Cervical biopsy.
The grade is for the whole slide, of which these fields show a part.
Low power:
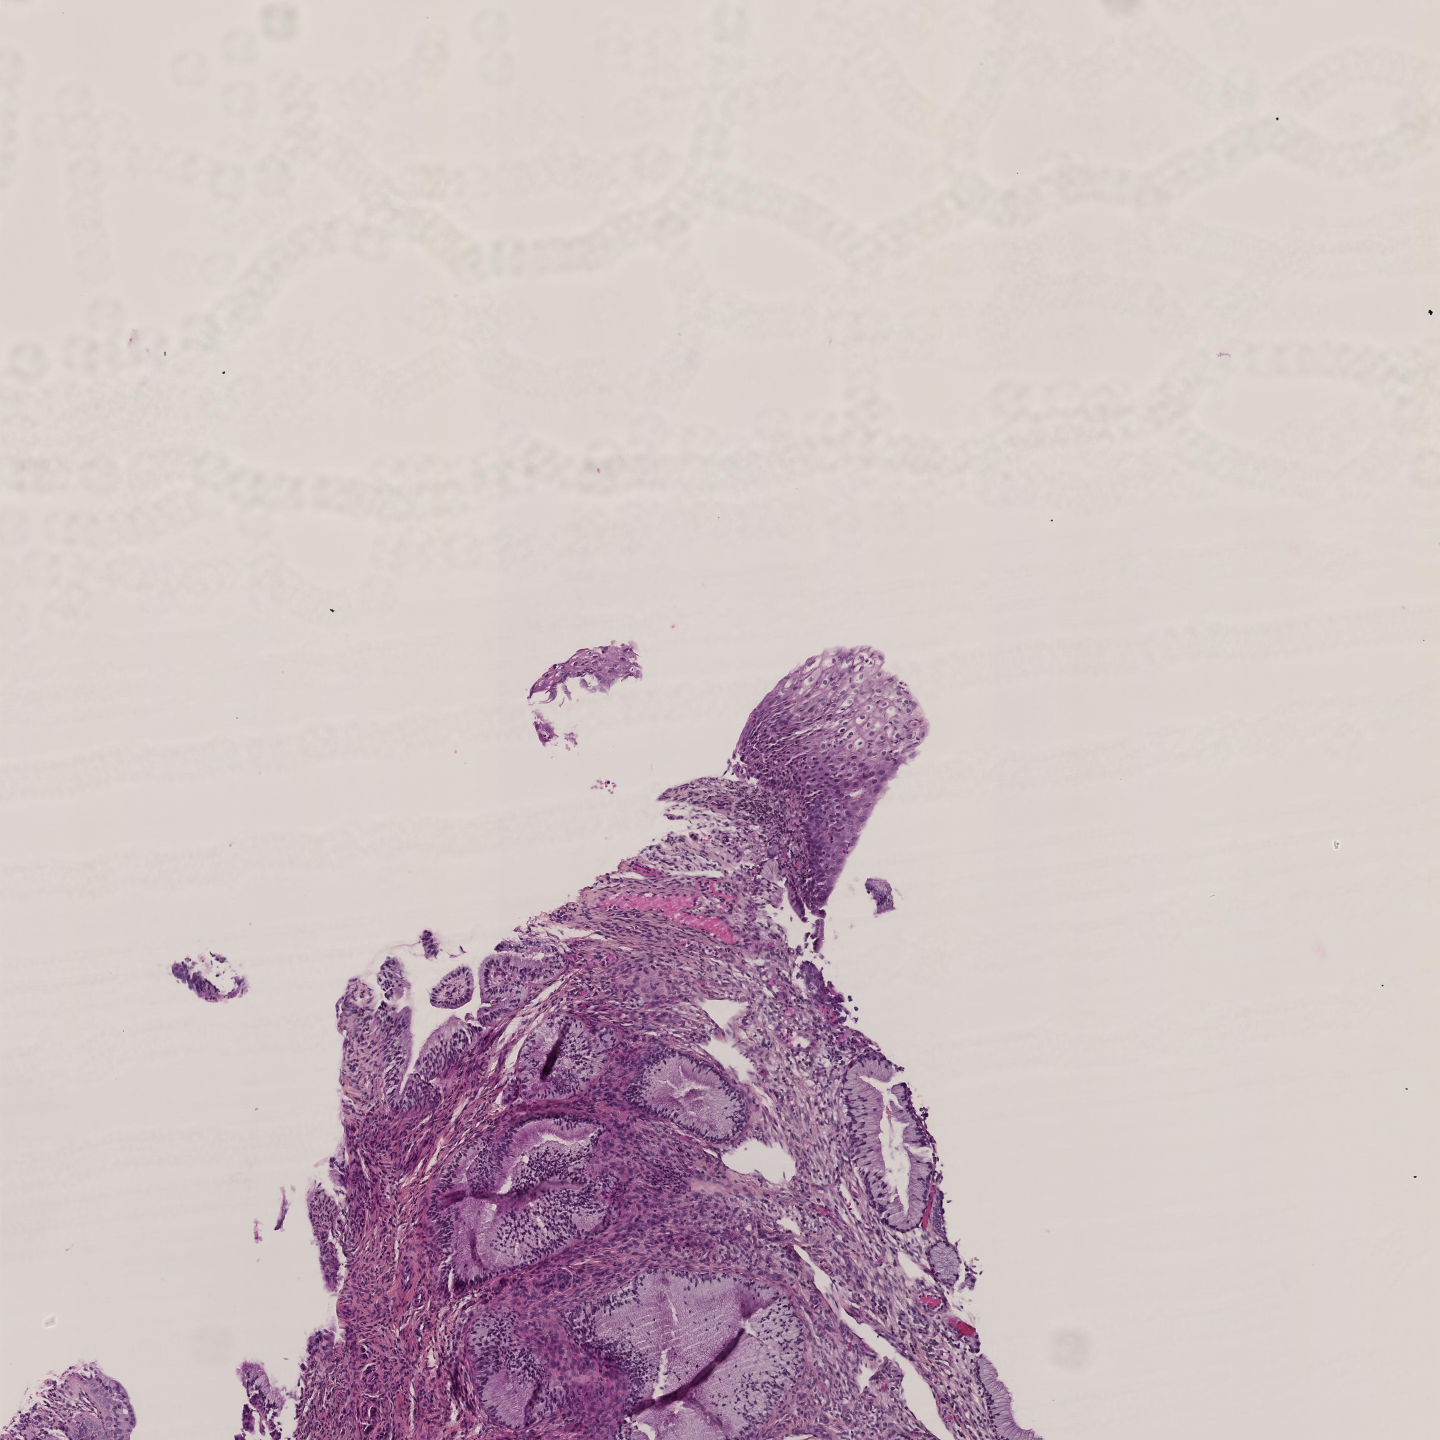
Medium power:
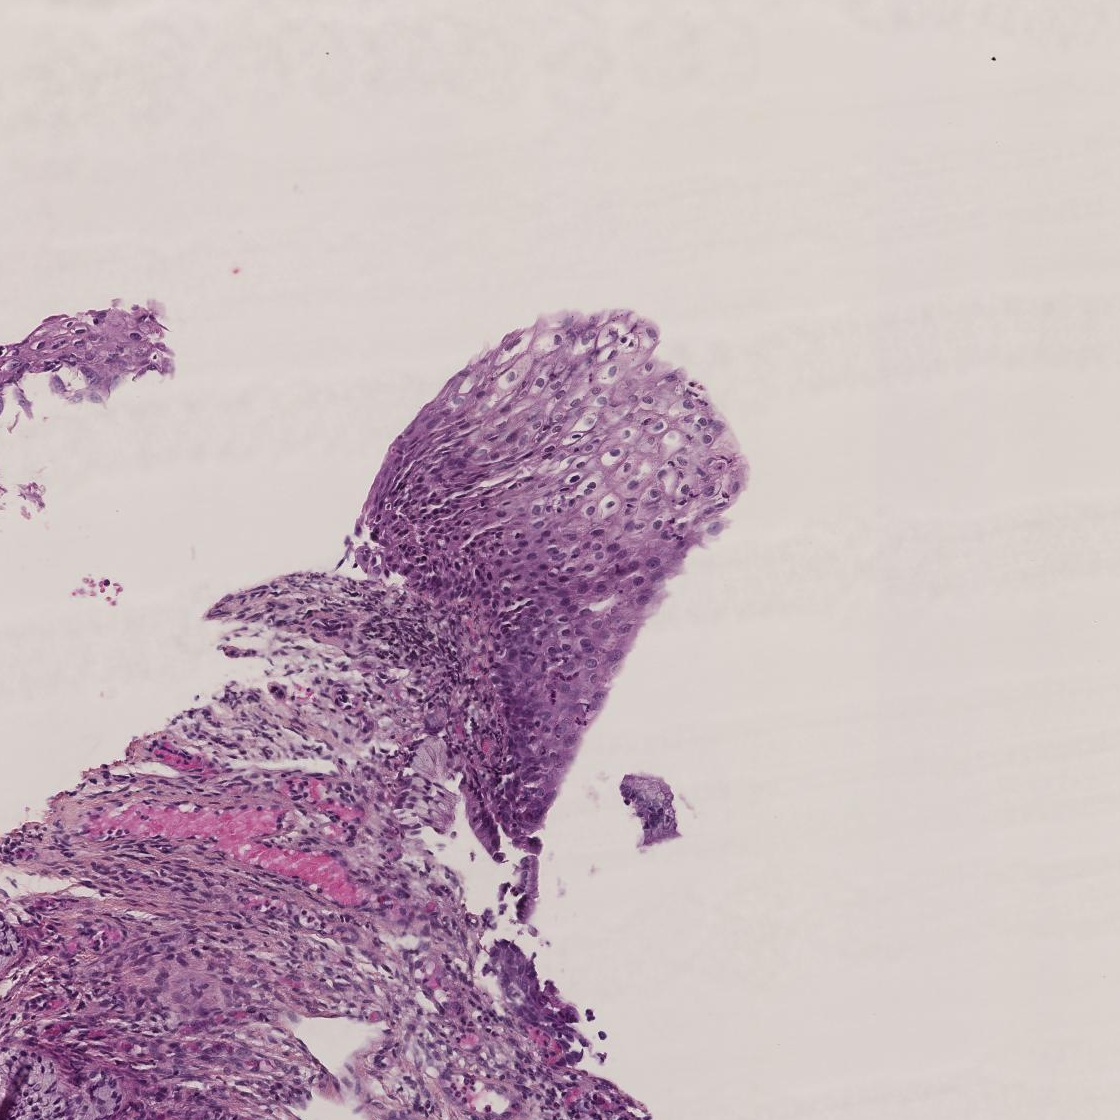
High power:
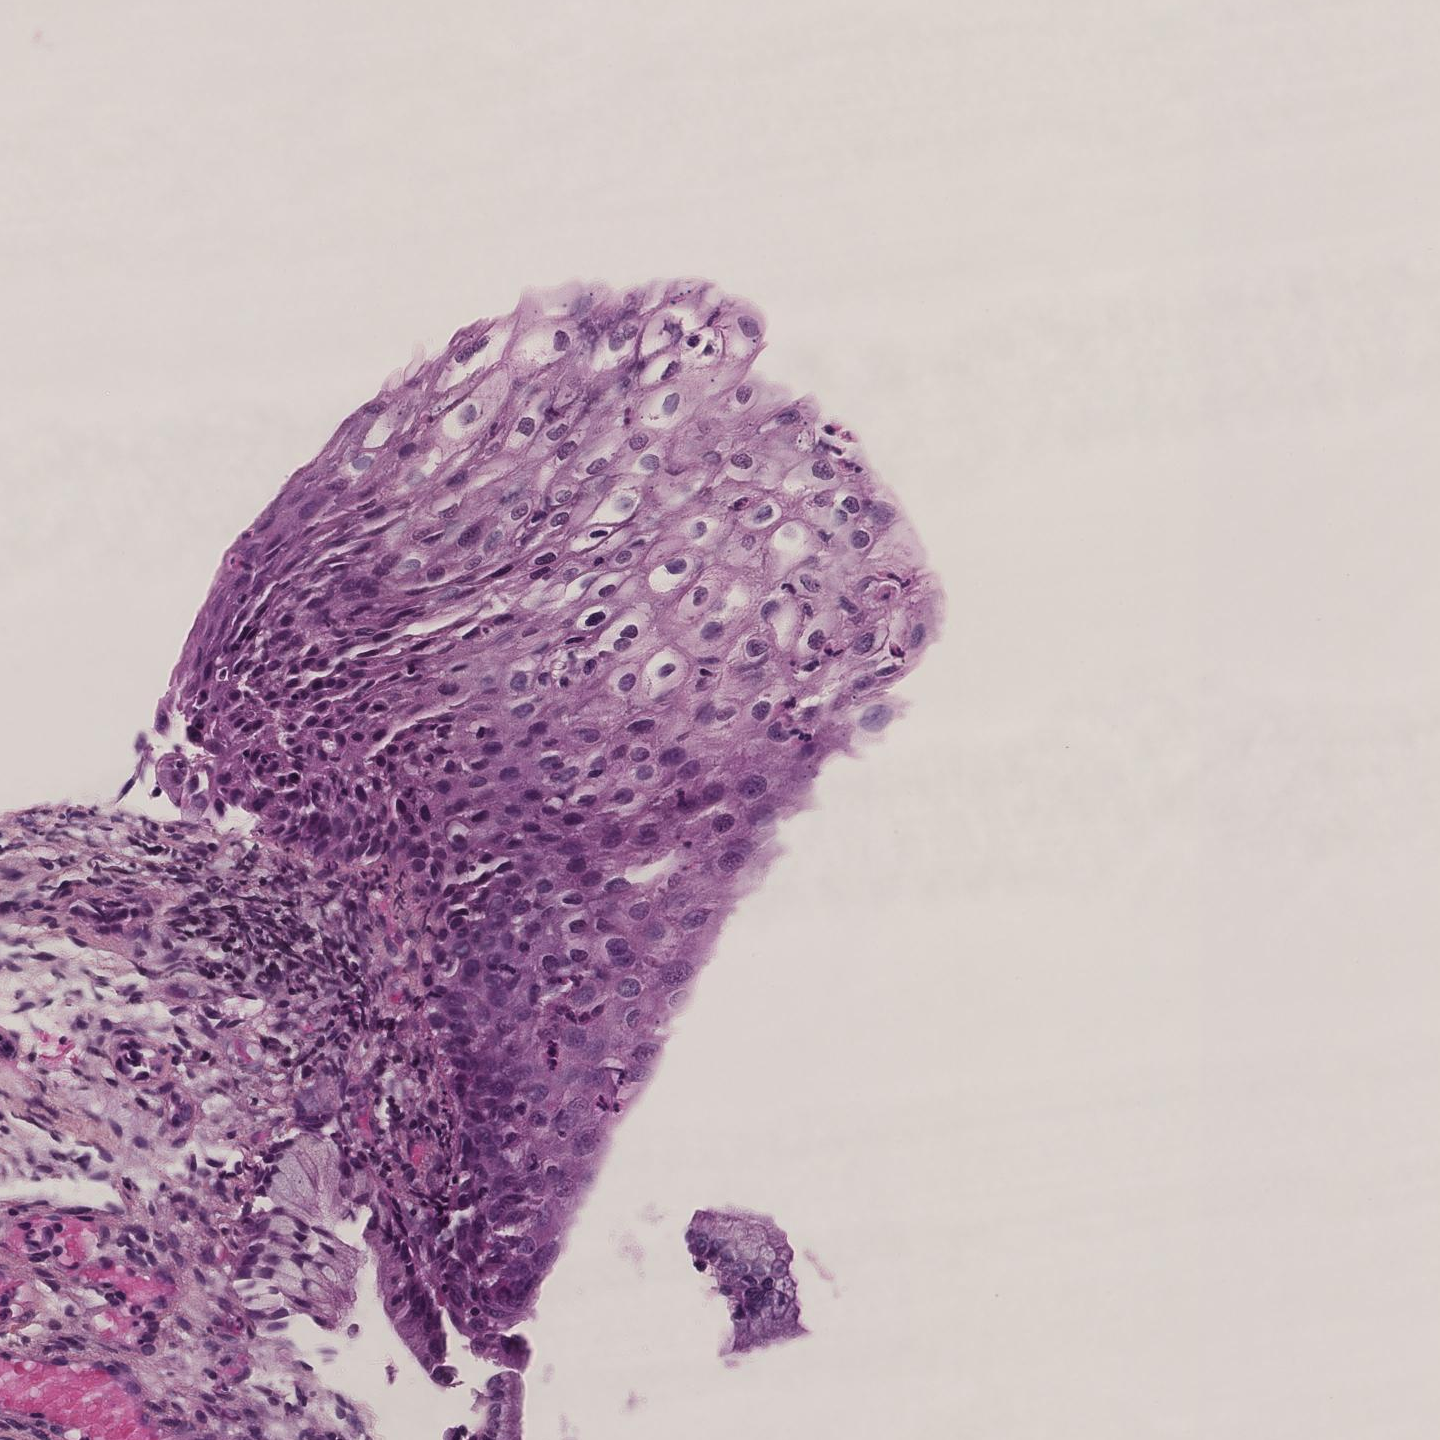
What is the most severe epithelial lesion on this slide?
Low-grade squamous intraepithelial lesion.